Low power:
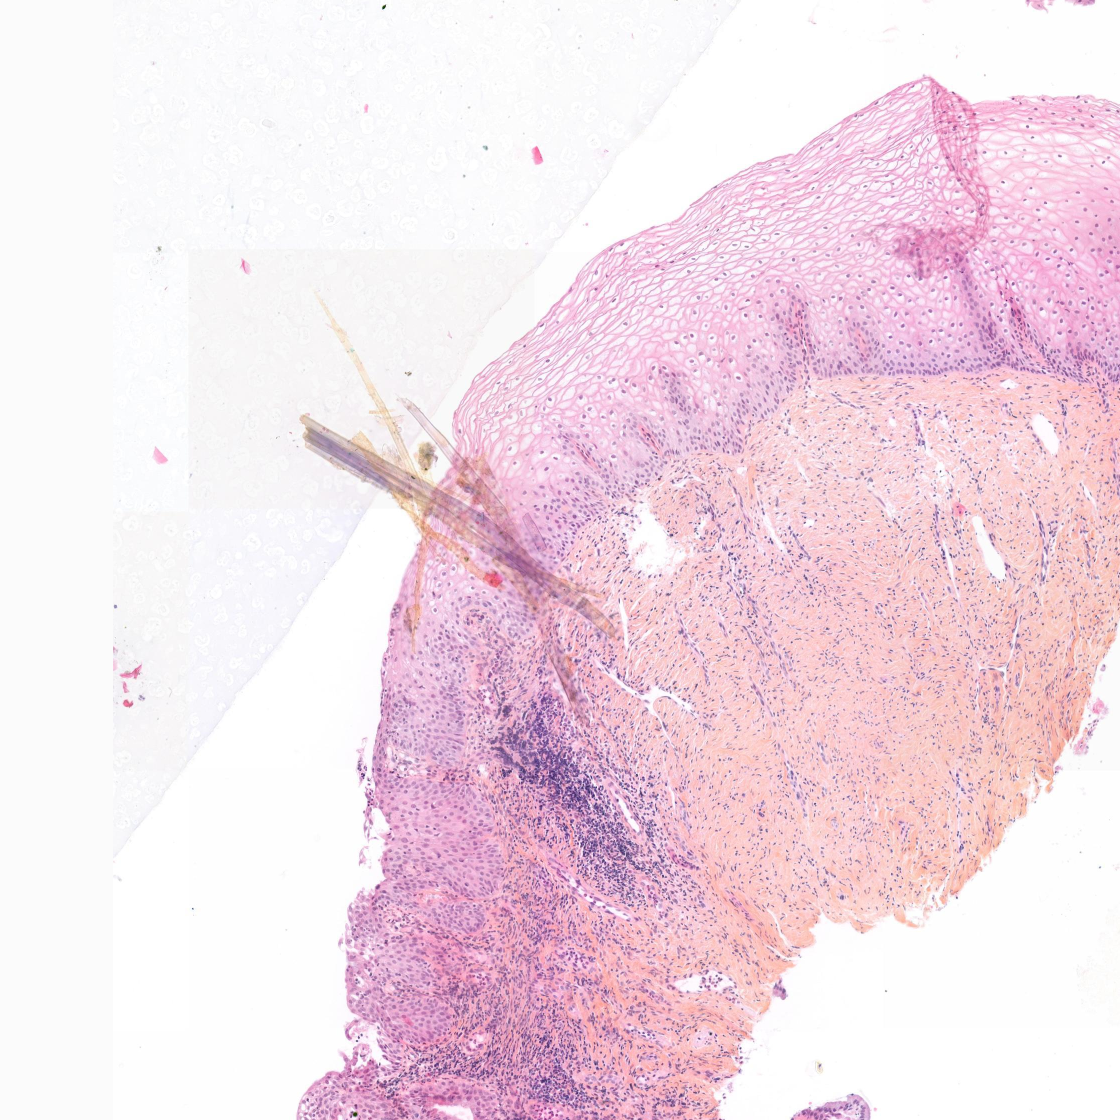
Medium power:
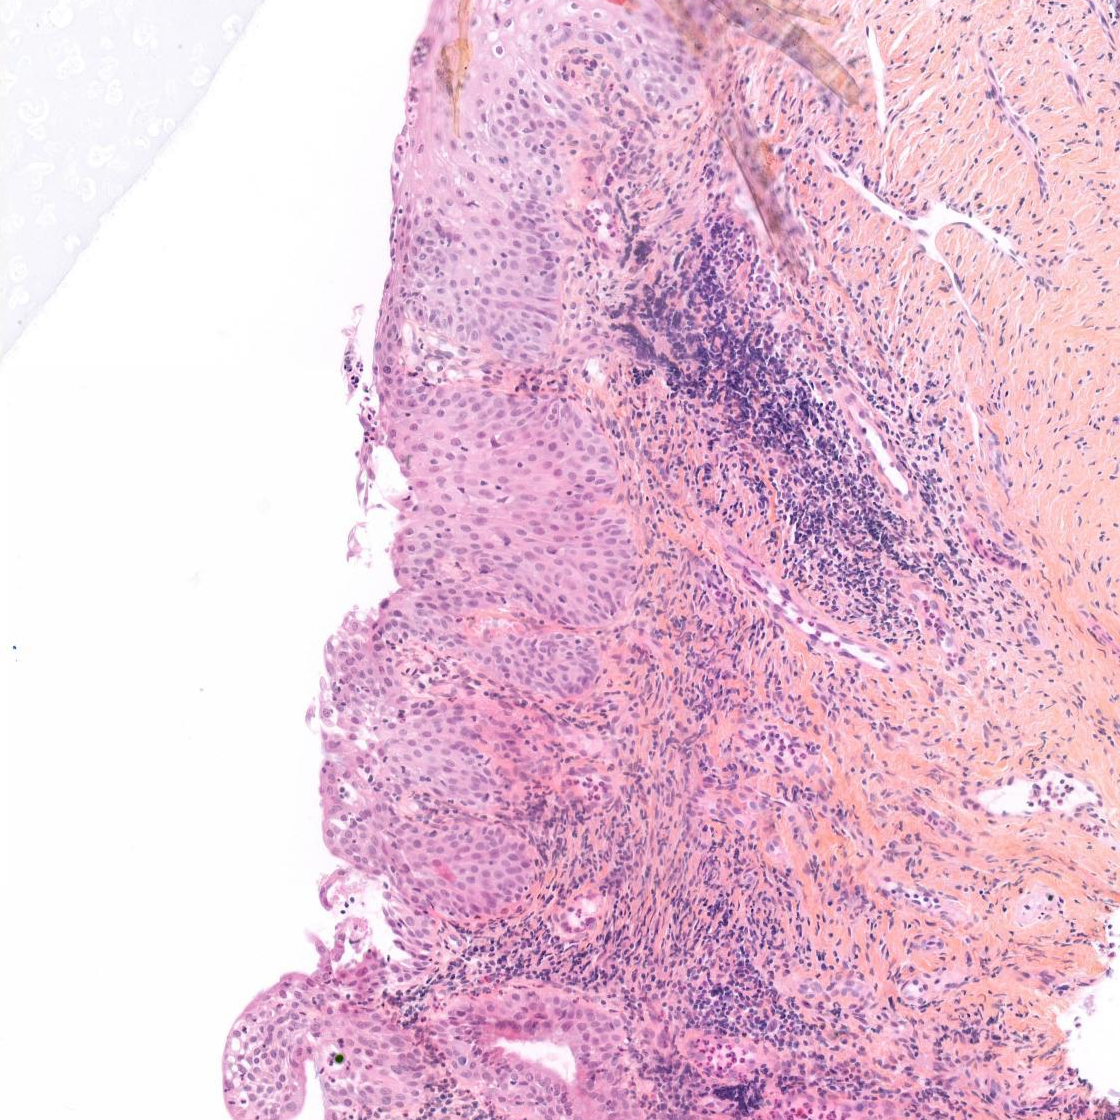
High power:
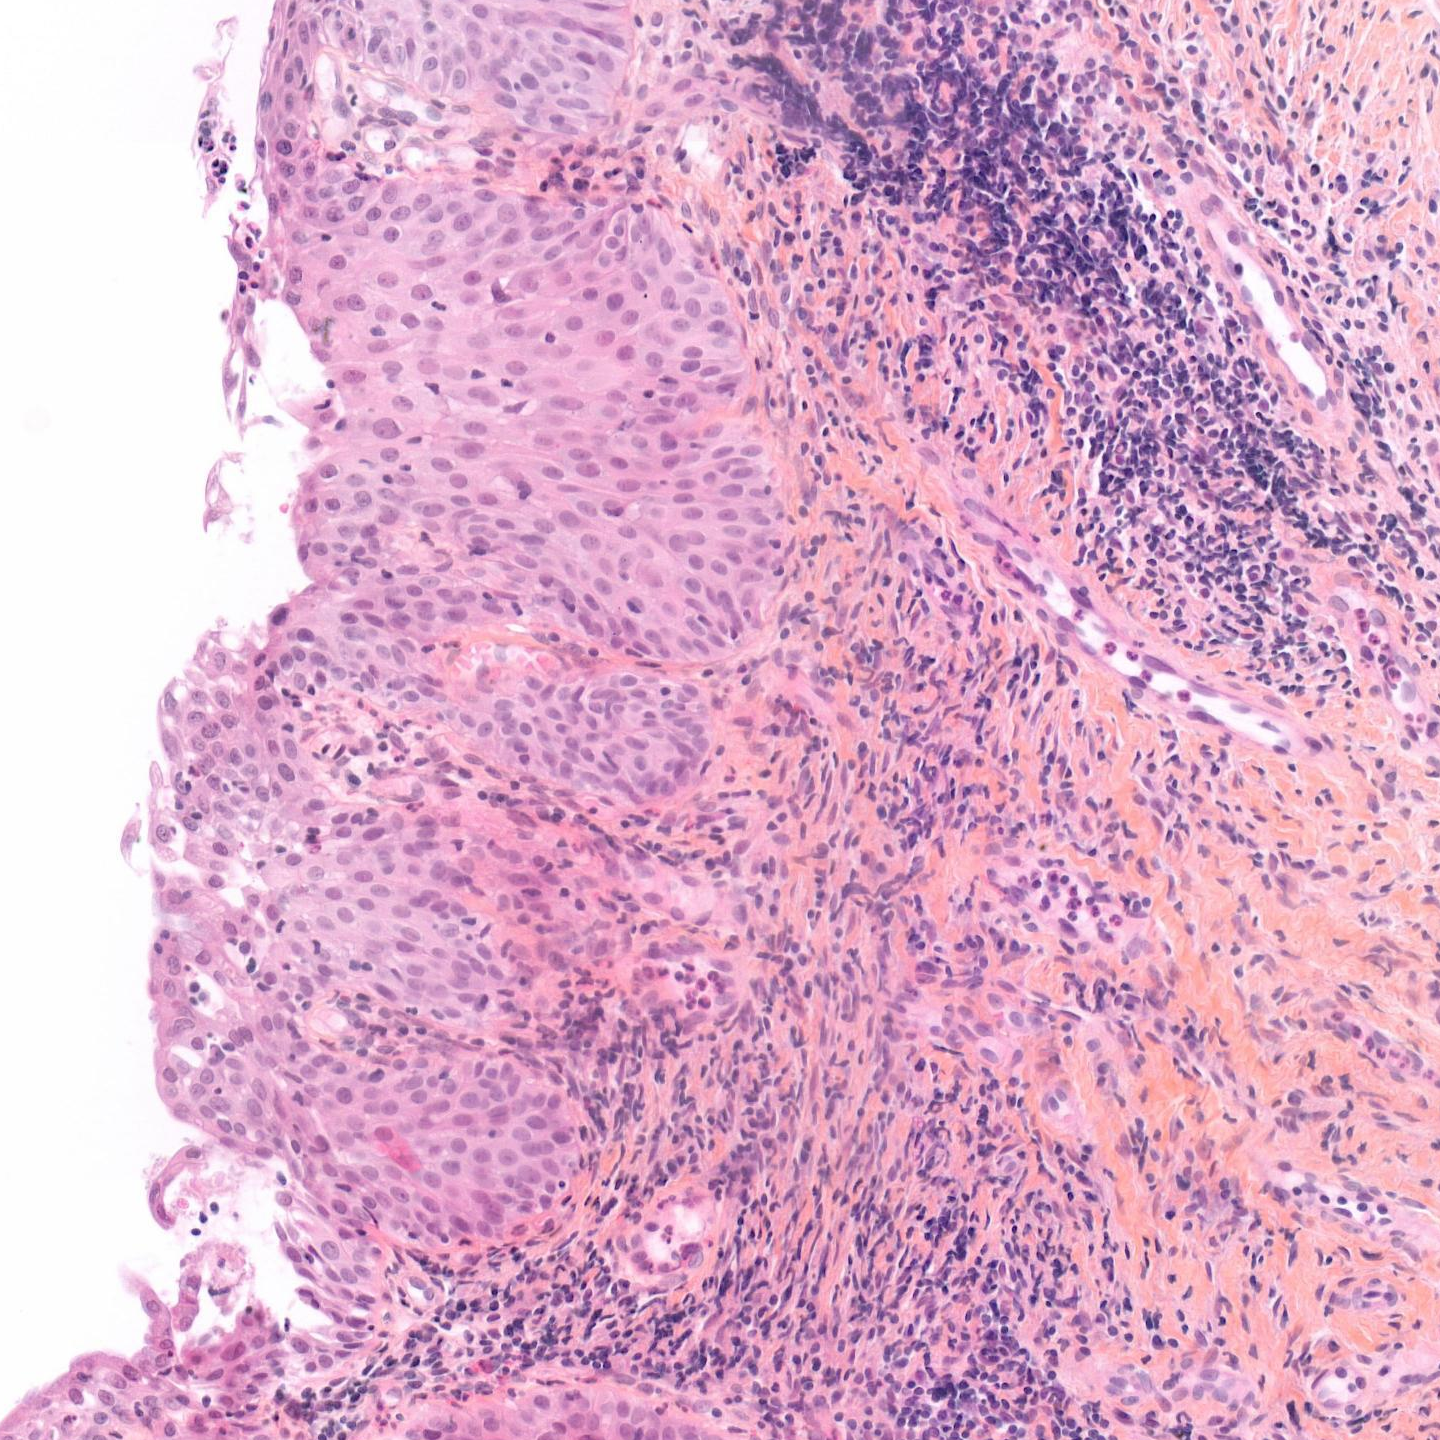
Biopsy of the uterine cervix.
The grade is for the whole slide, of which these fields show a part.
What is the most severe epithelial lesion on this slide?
Benign.